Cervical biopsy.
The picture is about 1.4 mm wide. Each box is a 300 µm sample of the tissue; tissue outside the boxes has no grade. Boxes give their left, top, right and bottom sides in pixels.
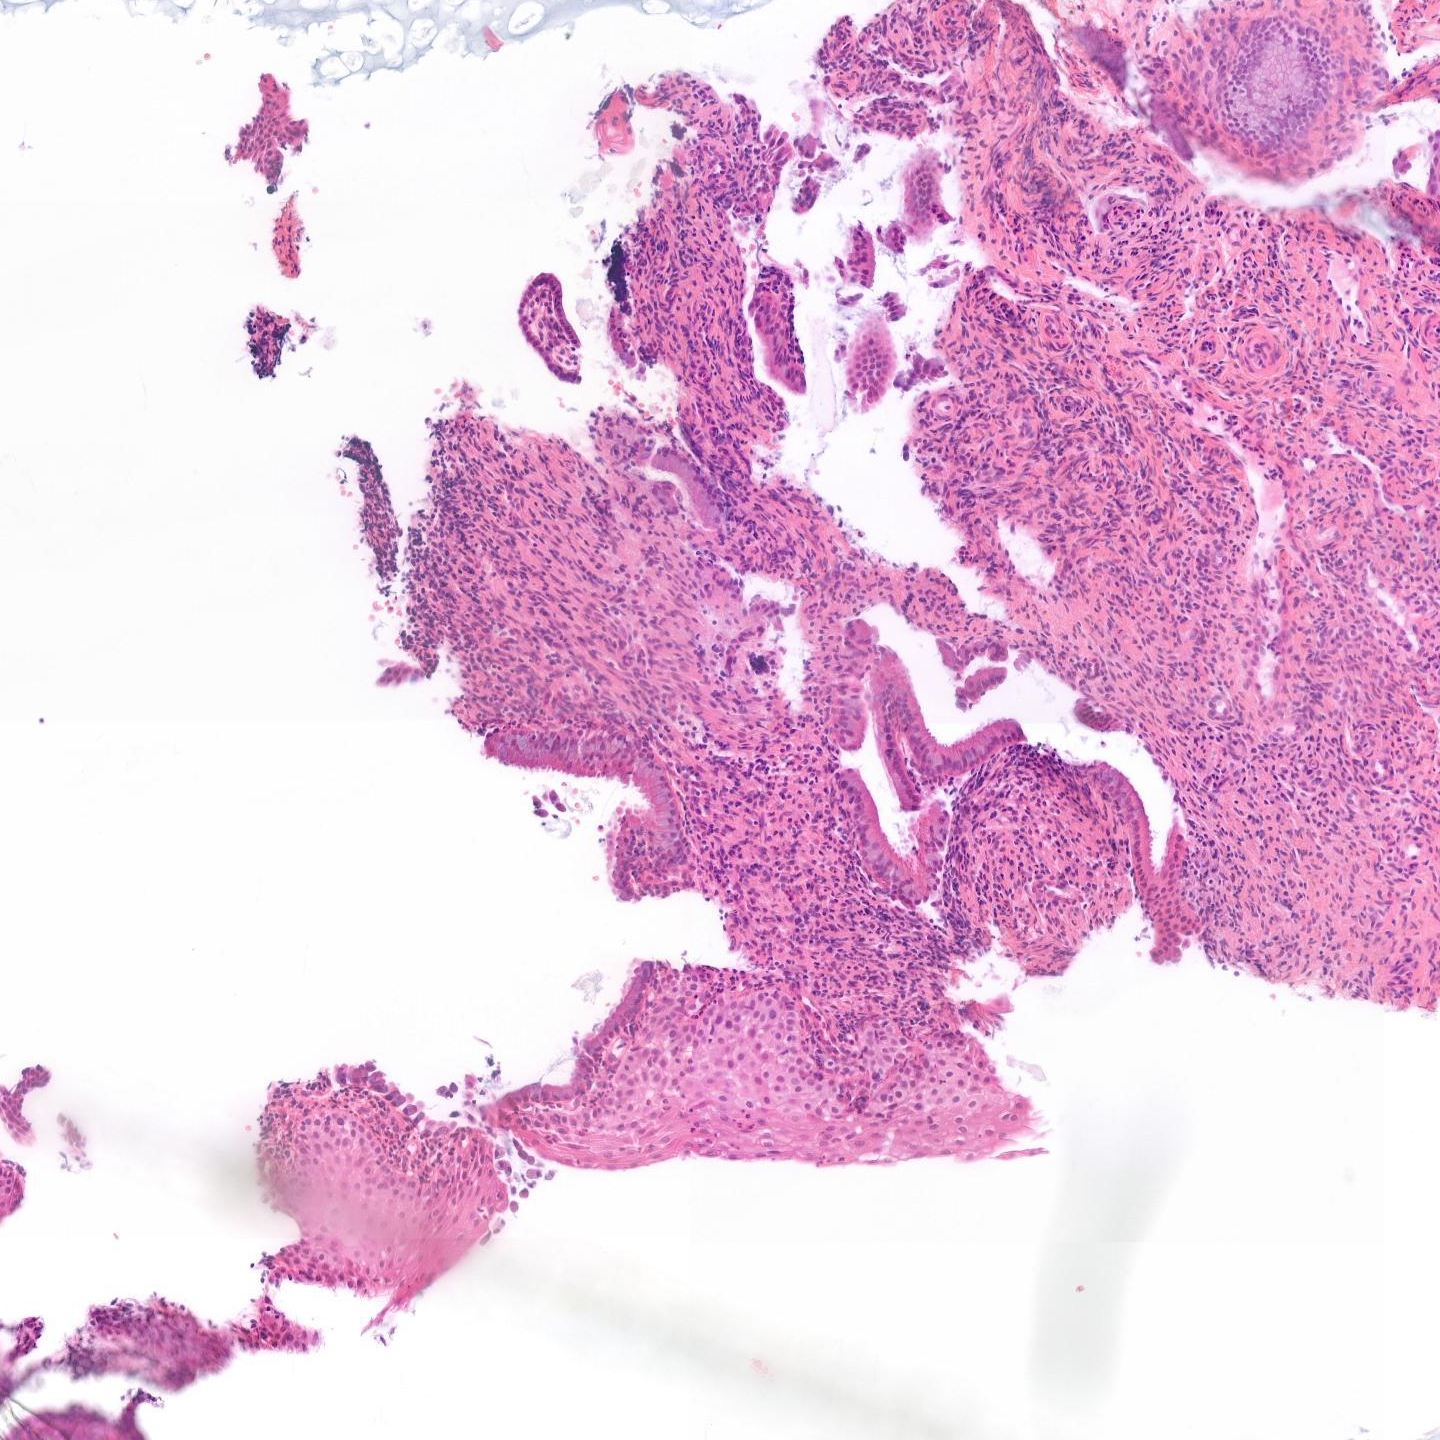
Benign: left=619, top=838, right=928, bottom=1147